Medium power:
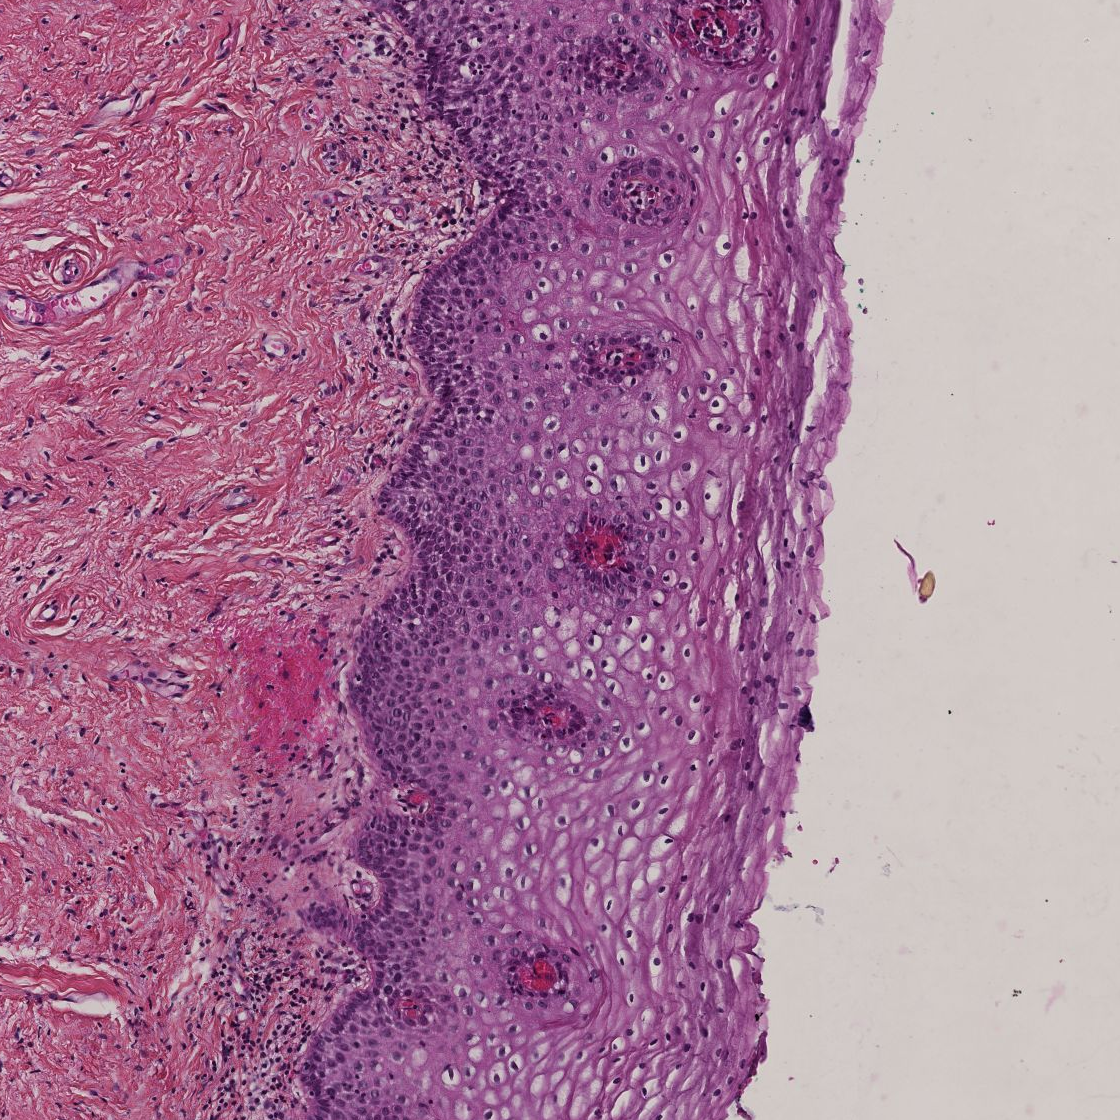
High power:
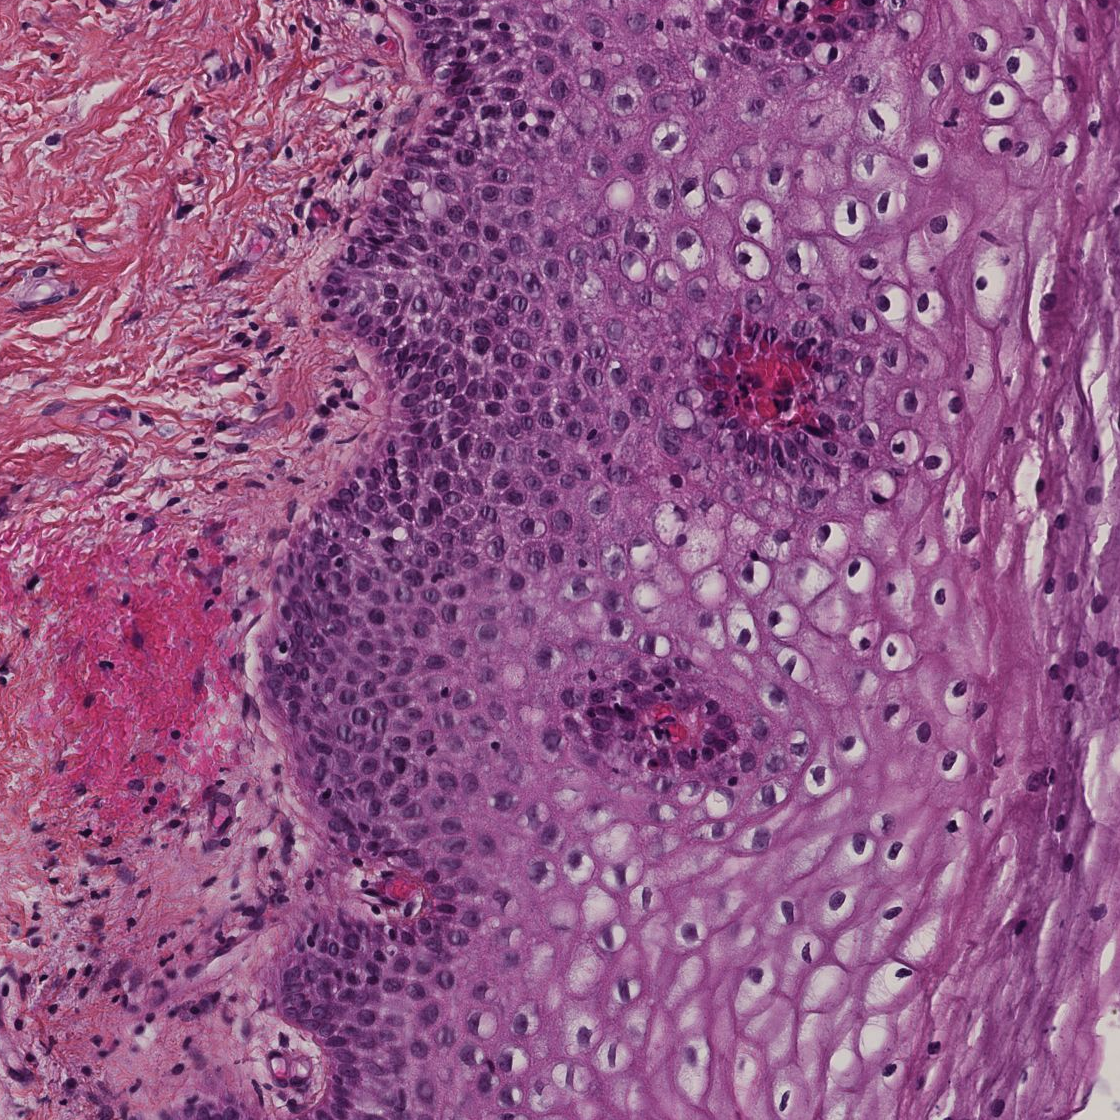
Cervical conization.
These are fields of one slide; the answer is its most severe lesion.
Slide grade: benign.